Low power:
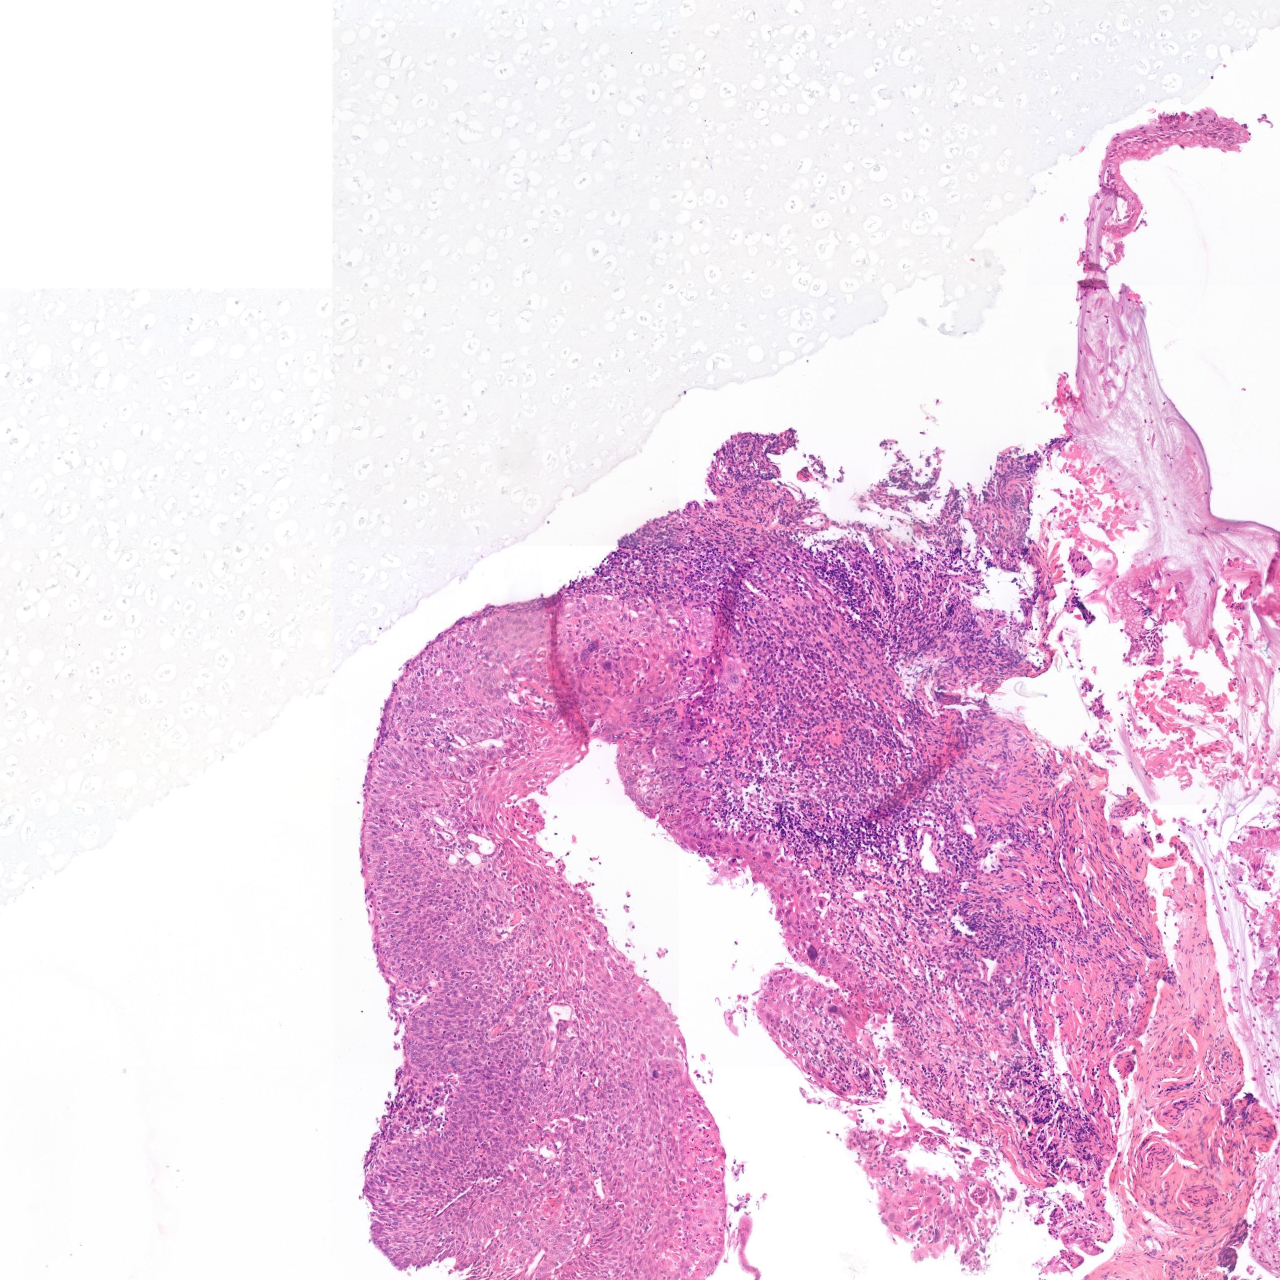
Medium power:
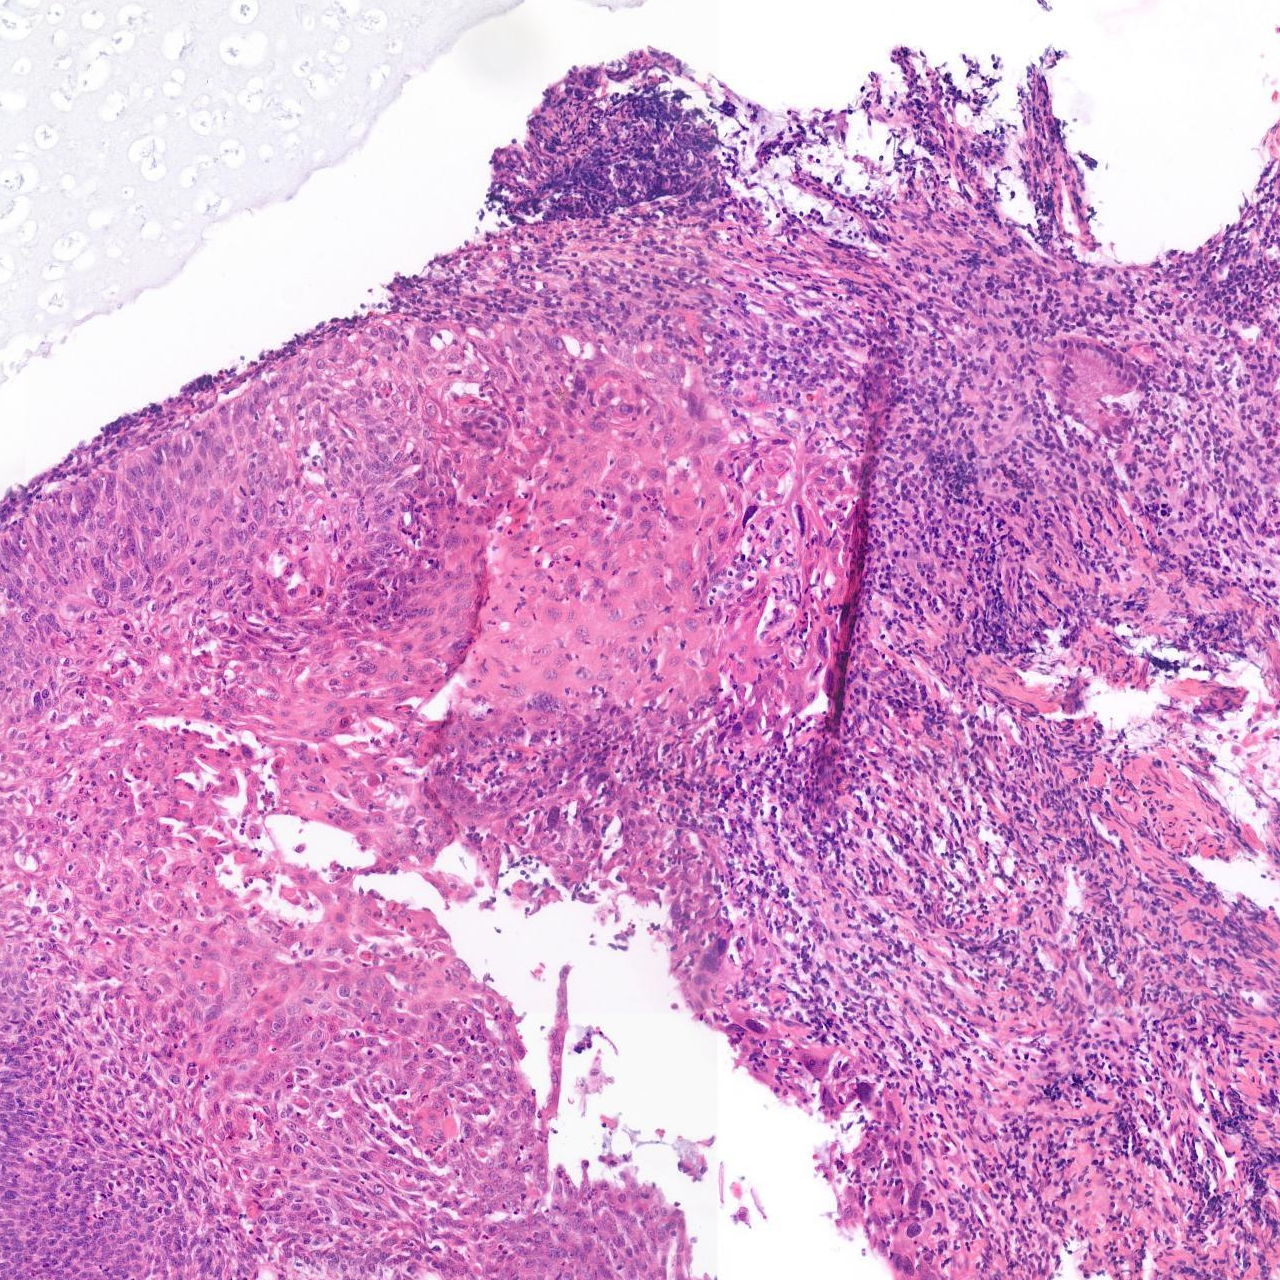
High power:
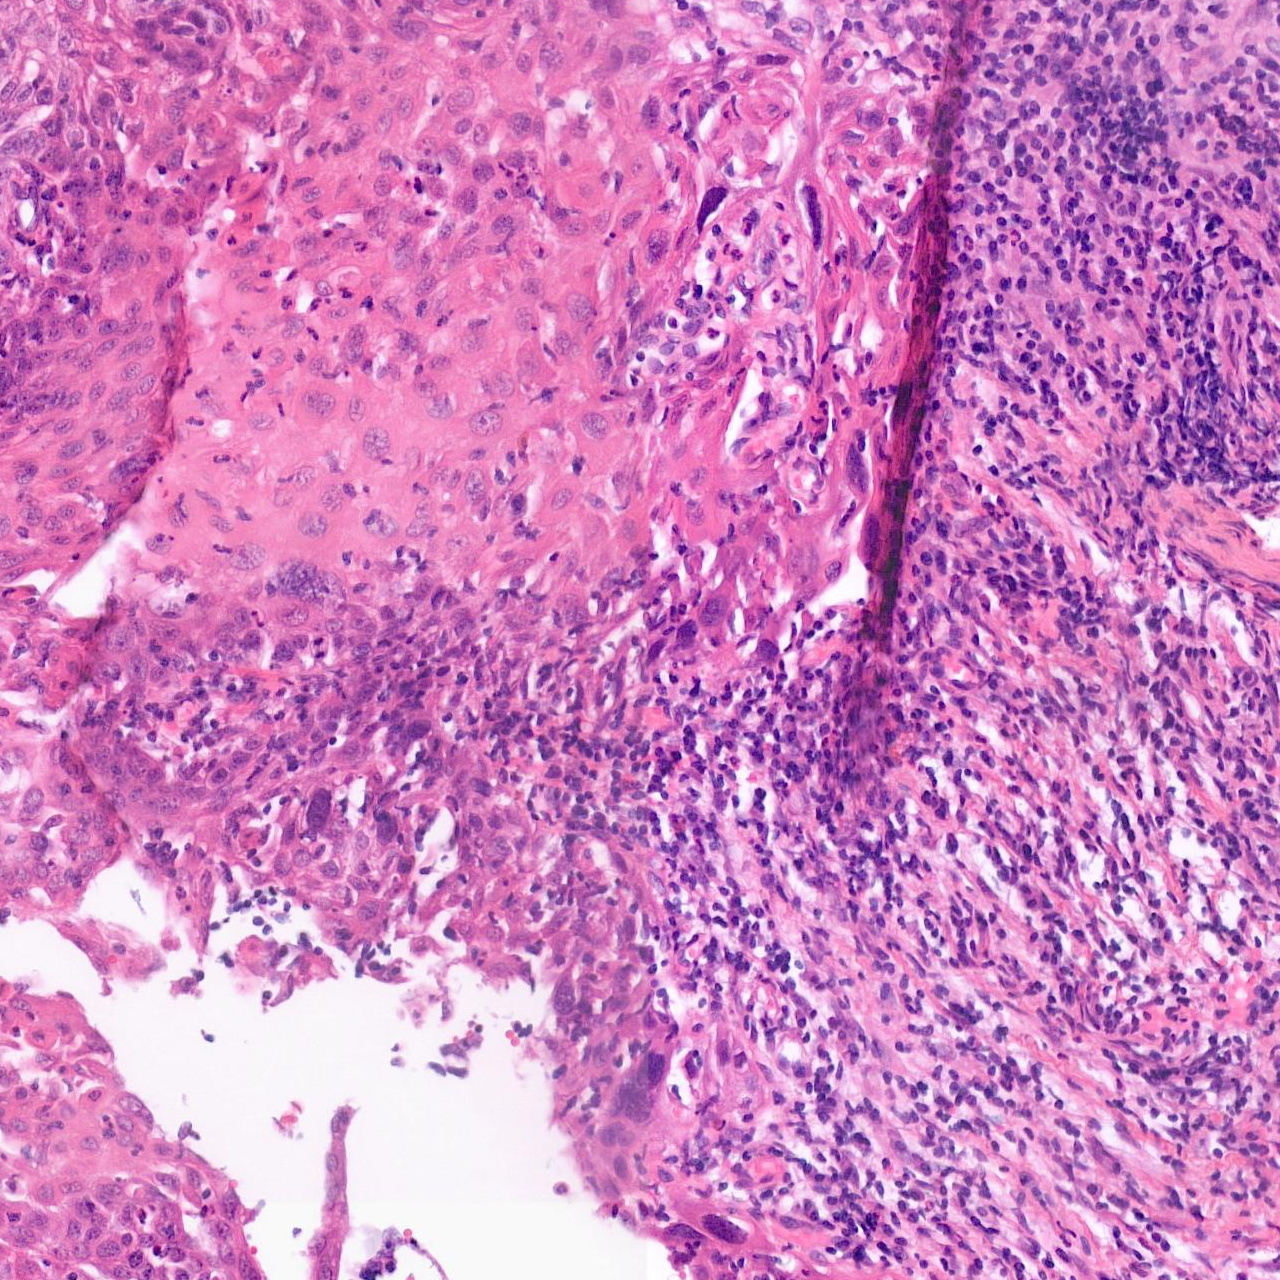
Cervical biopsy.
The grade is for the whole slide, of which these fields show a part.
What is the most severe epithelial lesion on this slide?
Slide grade: invasive cancer (squamous carcinoma).